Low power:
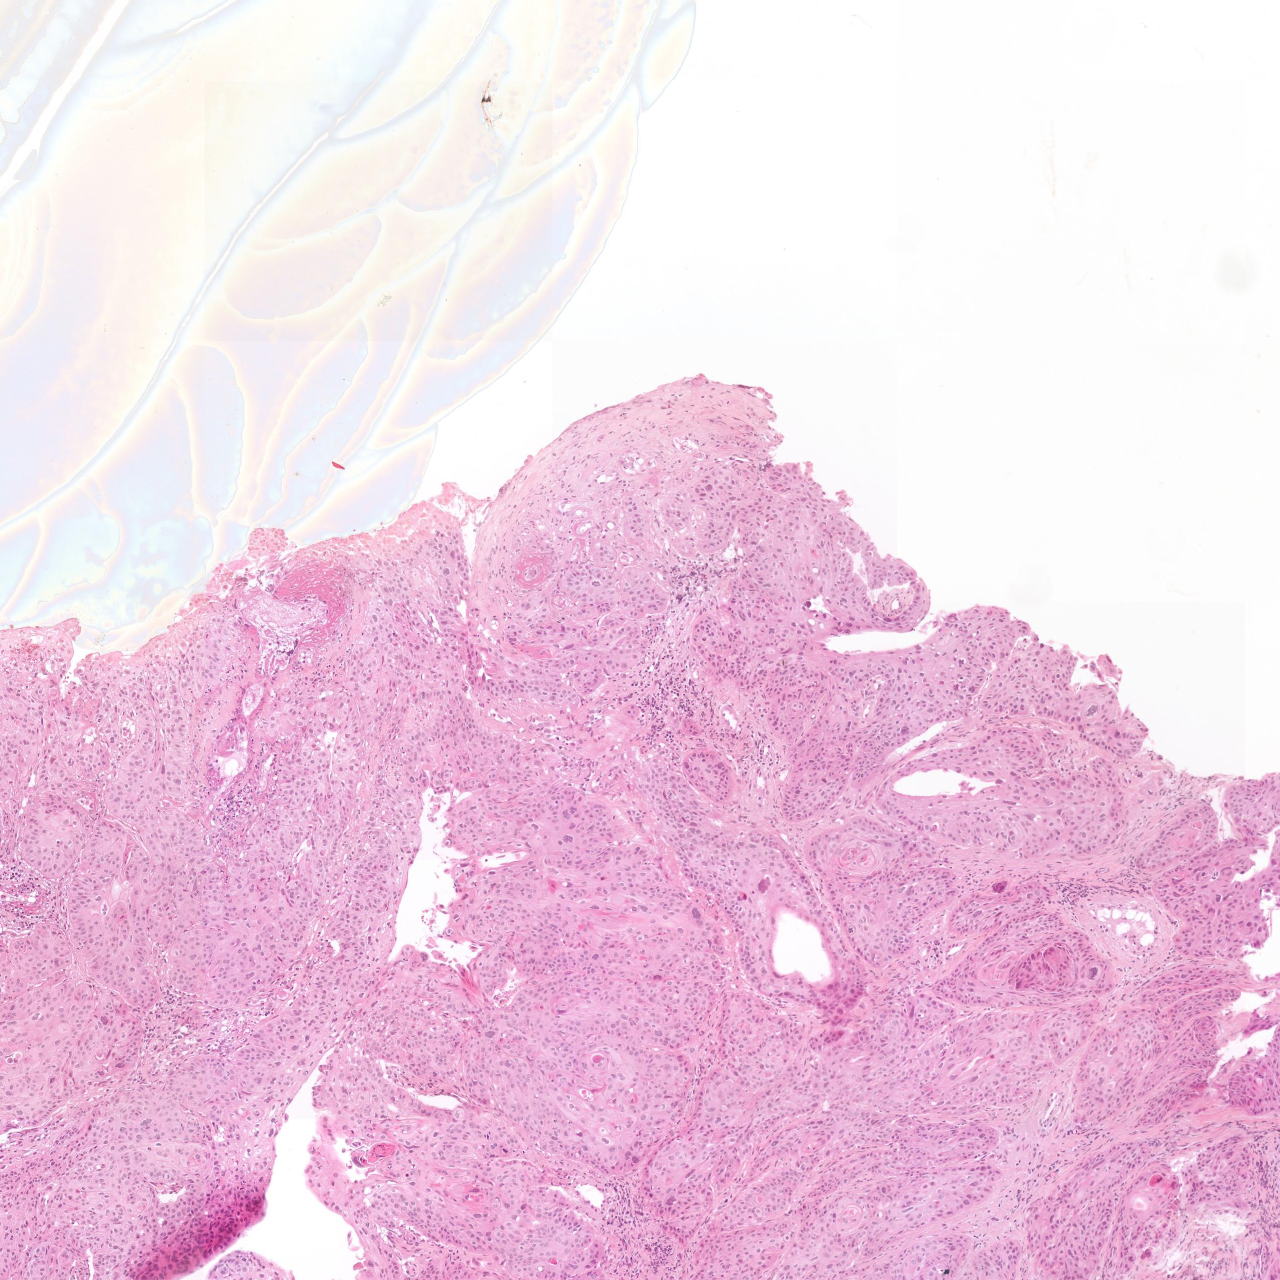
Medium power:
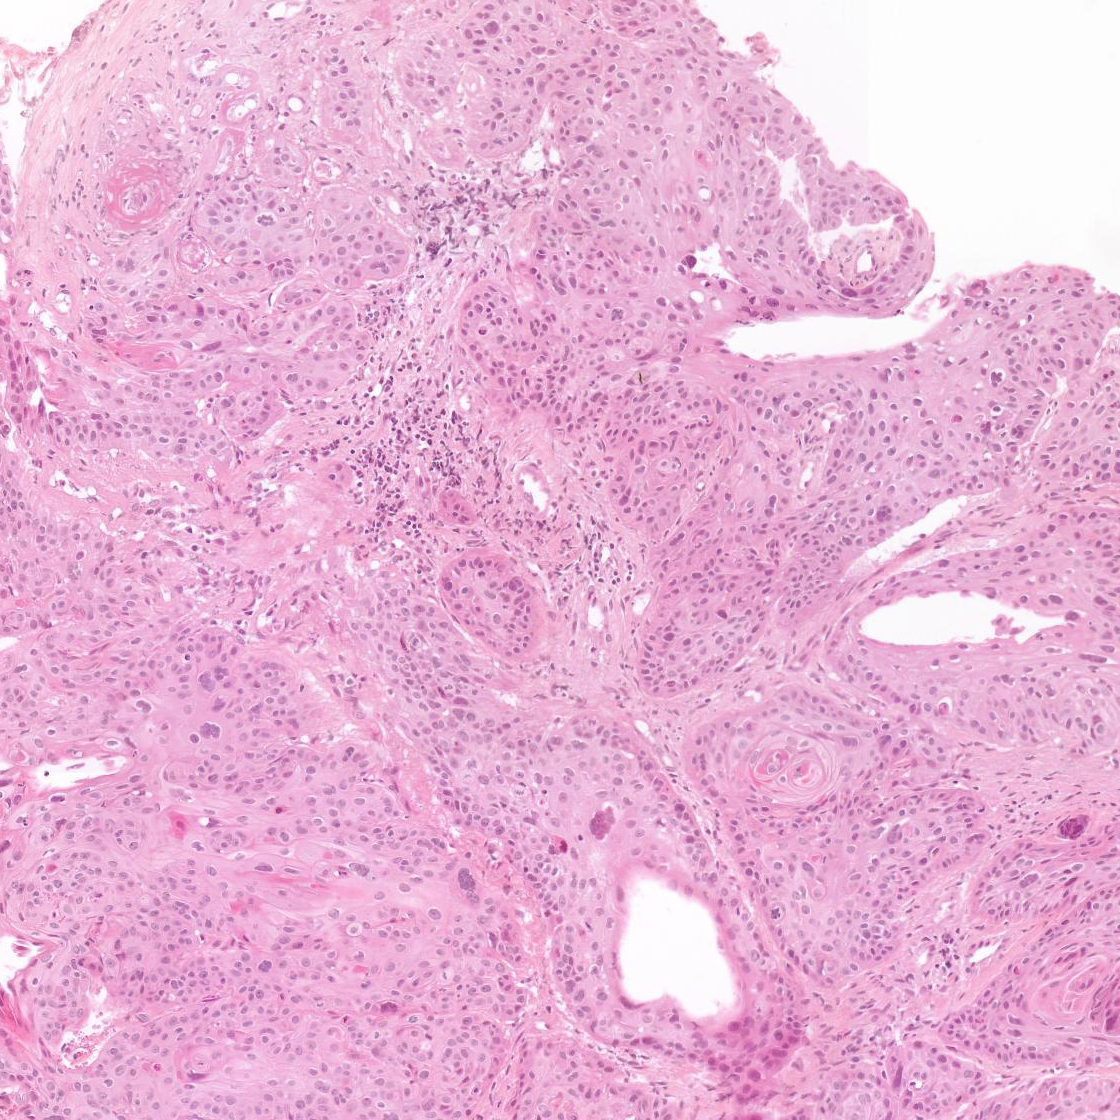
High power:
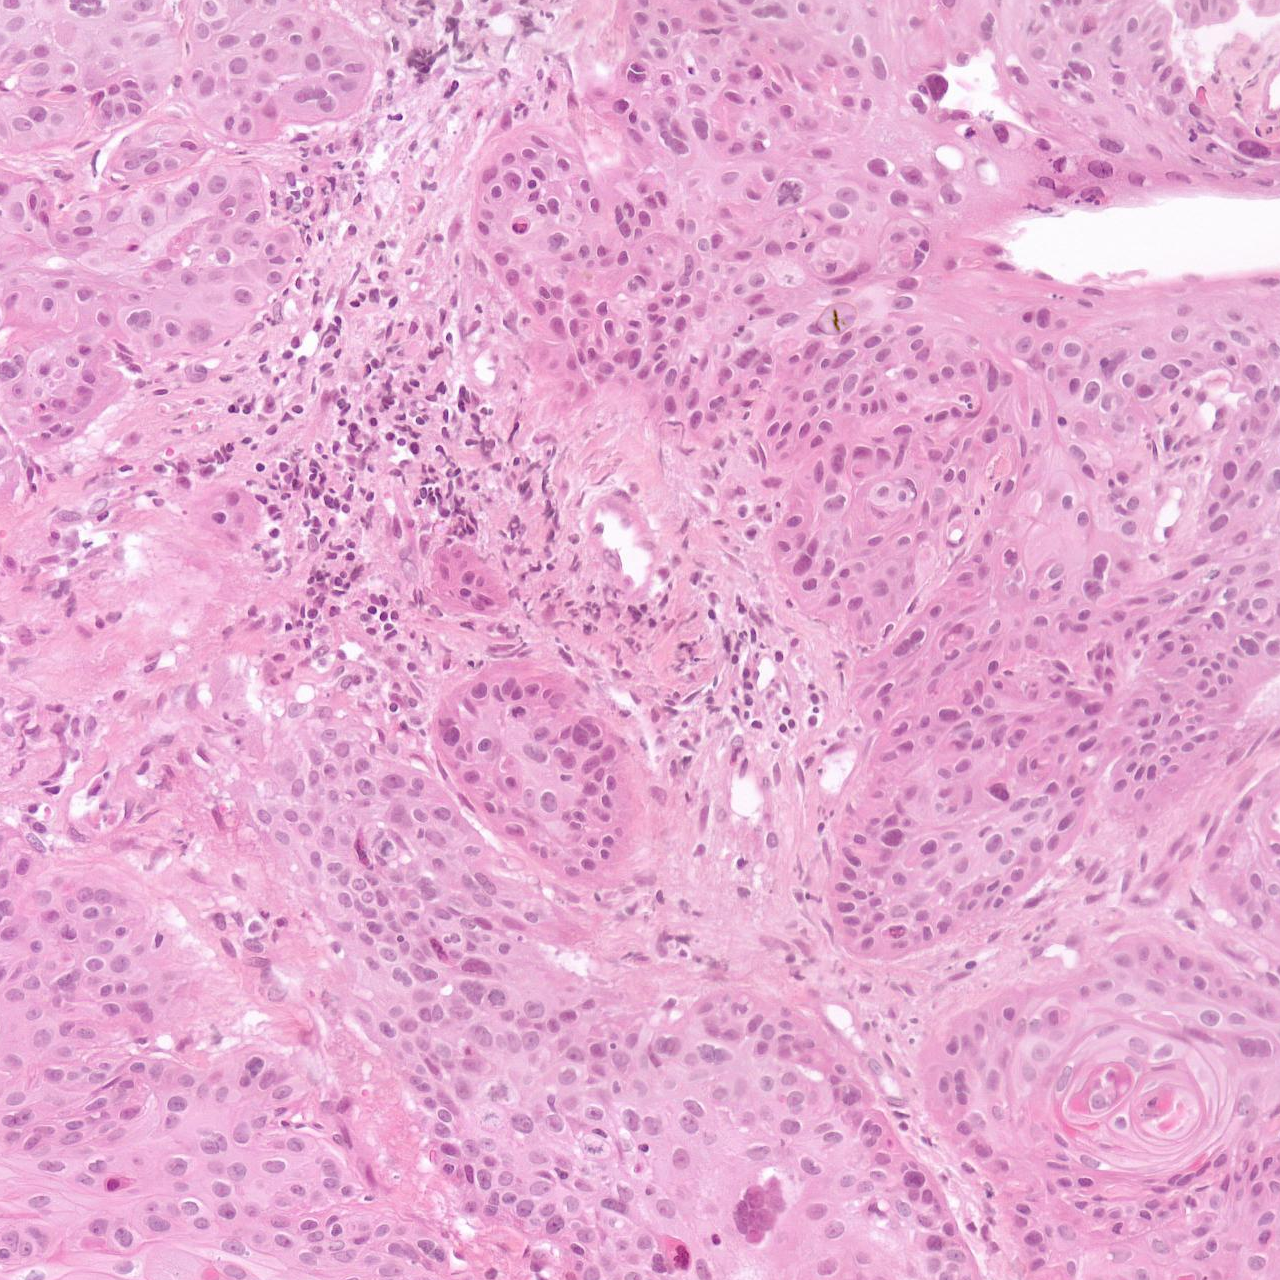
Biopsy of the uterine cervix.
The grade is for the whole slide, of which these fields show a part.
Most severe finding on the slide: invasive squamous carcinoma.